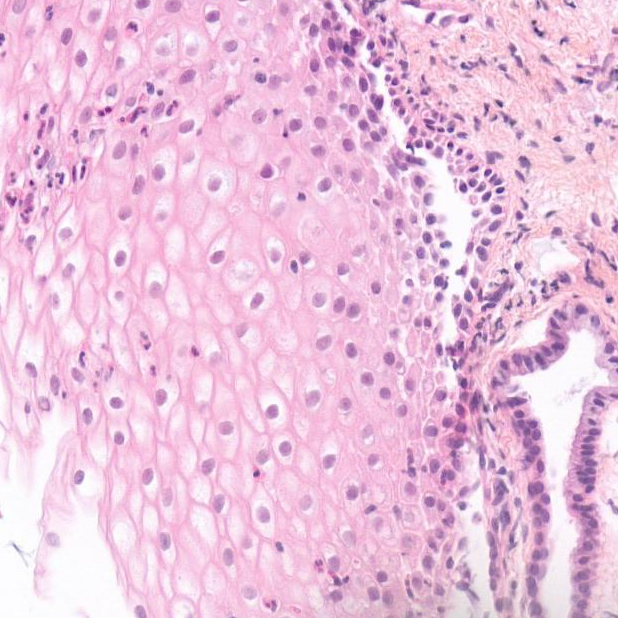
Cervical biopsy.
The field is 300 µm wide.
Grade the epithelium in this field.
Benign (normal or subnormal).